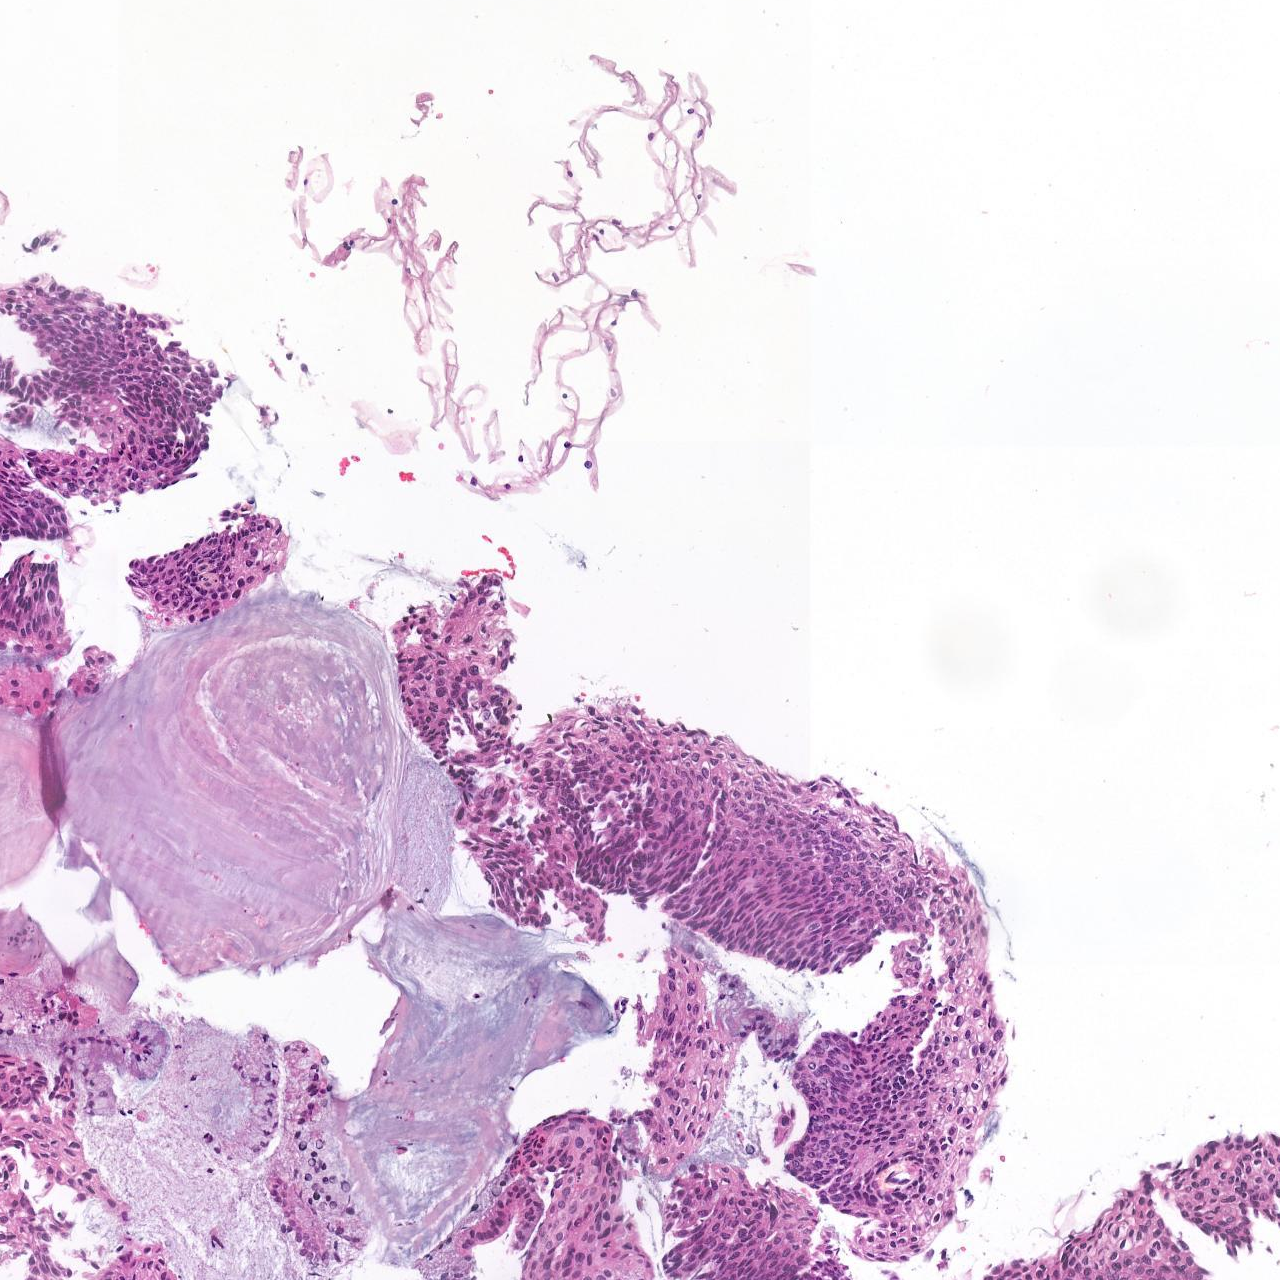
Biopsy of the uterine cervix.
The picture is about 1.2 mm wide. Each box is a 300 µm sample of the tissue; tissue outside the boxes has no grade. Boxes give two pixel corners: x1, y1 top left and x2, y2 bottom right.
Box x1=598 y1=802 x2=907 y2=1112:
HSIL (high-grade squamous intraepithelial lesion).